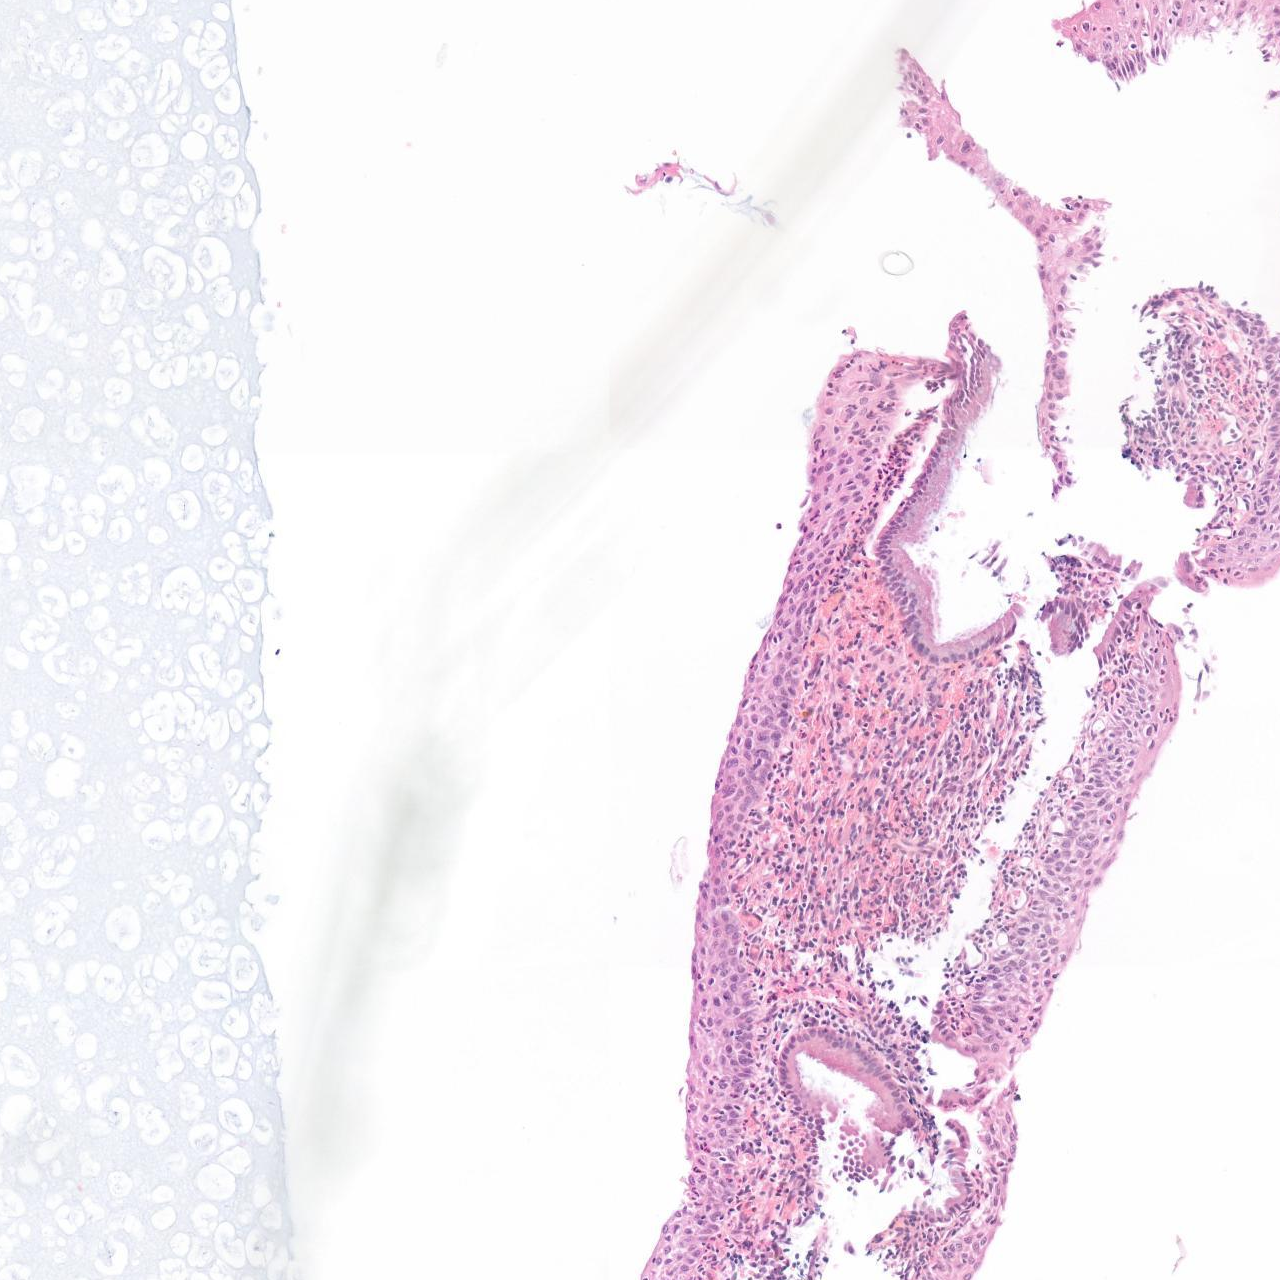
Cervical biopsy.
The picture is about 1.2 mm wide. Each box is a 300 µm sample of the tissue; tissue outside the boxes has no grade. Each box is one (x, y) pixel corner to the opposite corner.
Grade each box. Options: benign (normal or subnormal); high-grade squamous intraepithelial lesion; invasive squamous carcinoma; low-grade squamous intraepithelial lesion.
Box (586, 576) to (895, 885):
Low-grade squamous intraepithelial lesion.
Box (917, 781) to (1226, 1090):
Low-grade squamous intraepithelial lesion.
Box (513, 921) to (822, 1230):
Low-grade squamous intraepithelial lesion.